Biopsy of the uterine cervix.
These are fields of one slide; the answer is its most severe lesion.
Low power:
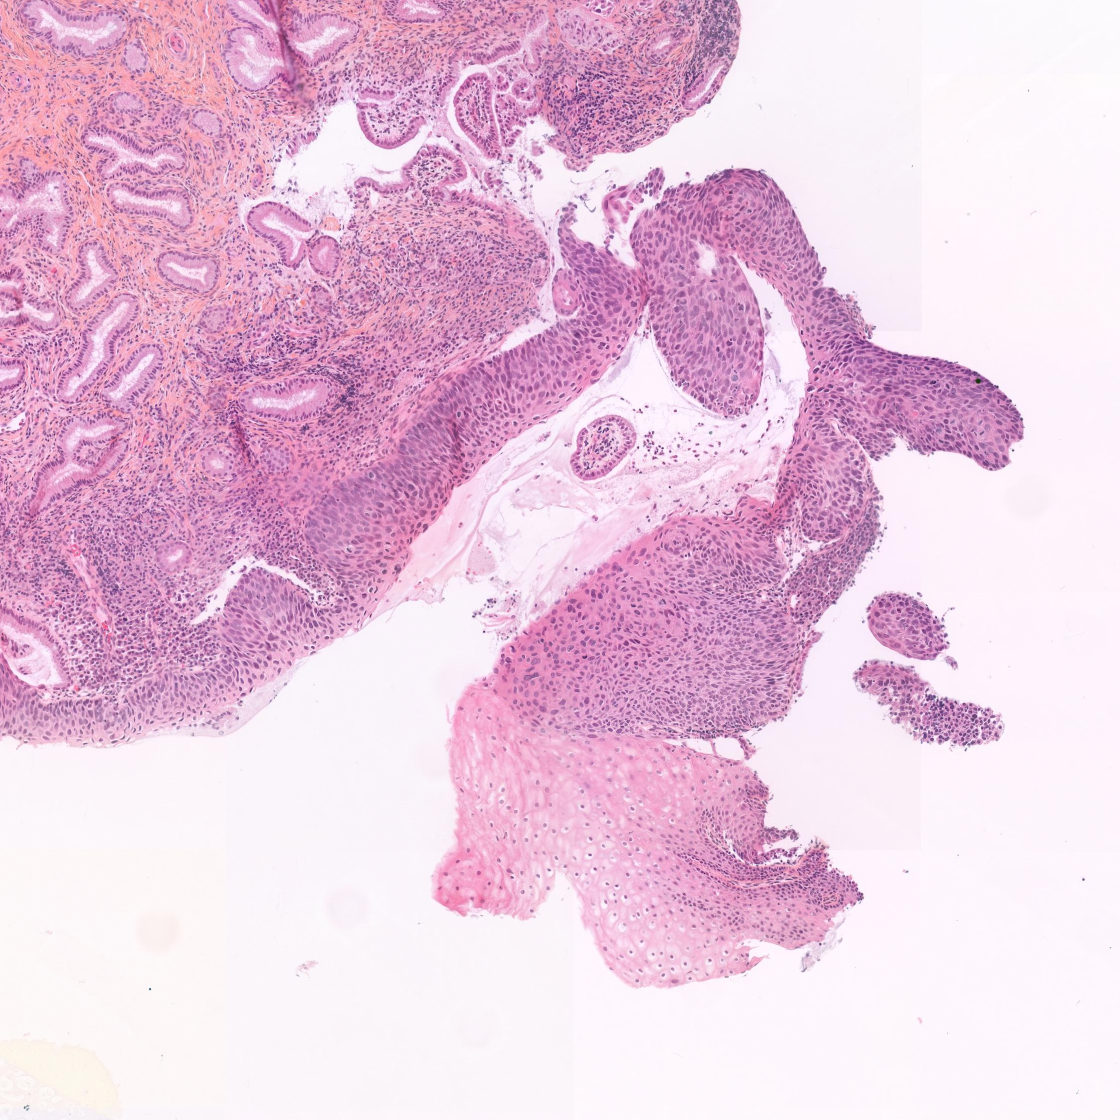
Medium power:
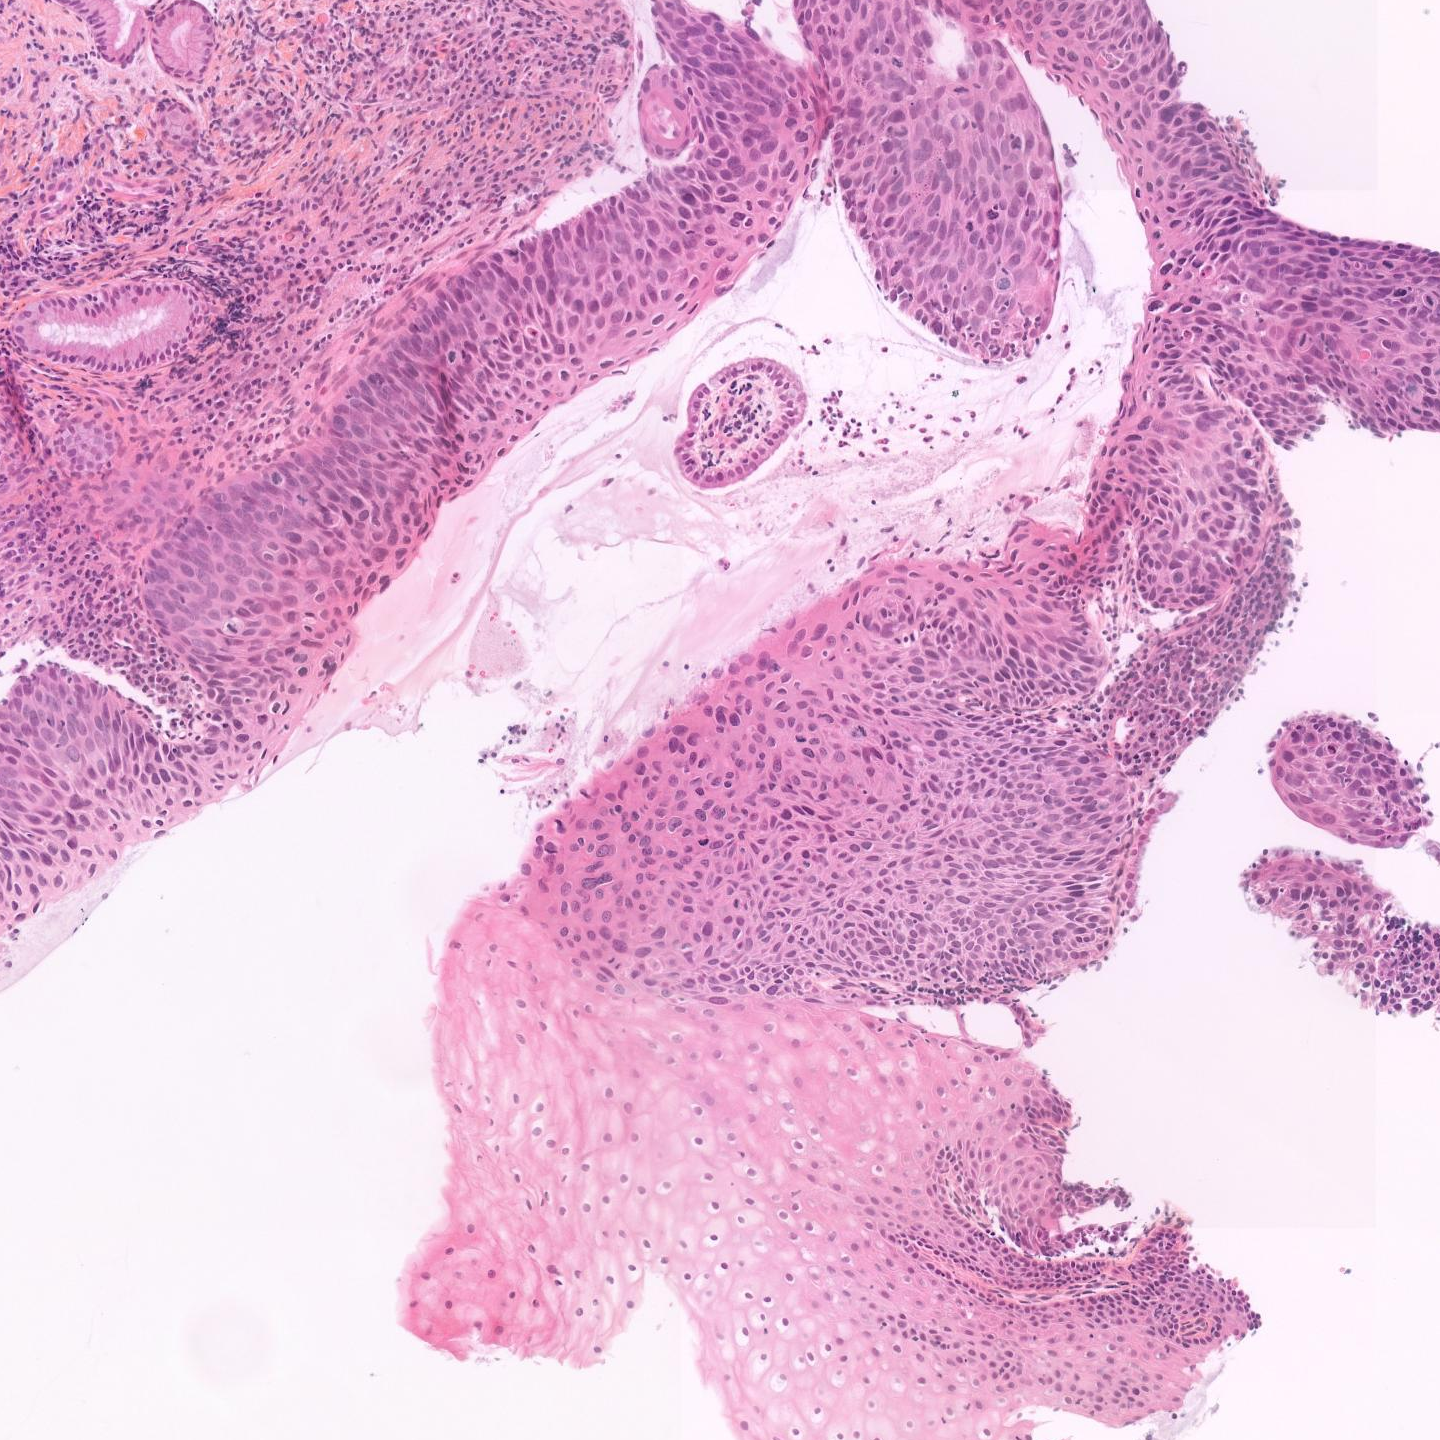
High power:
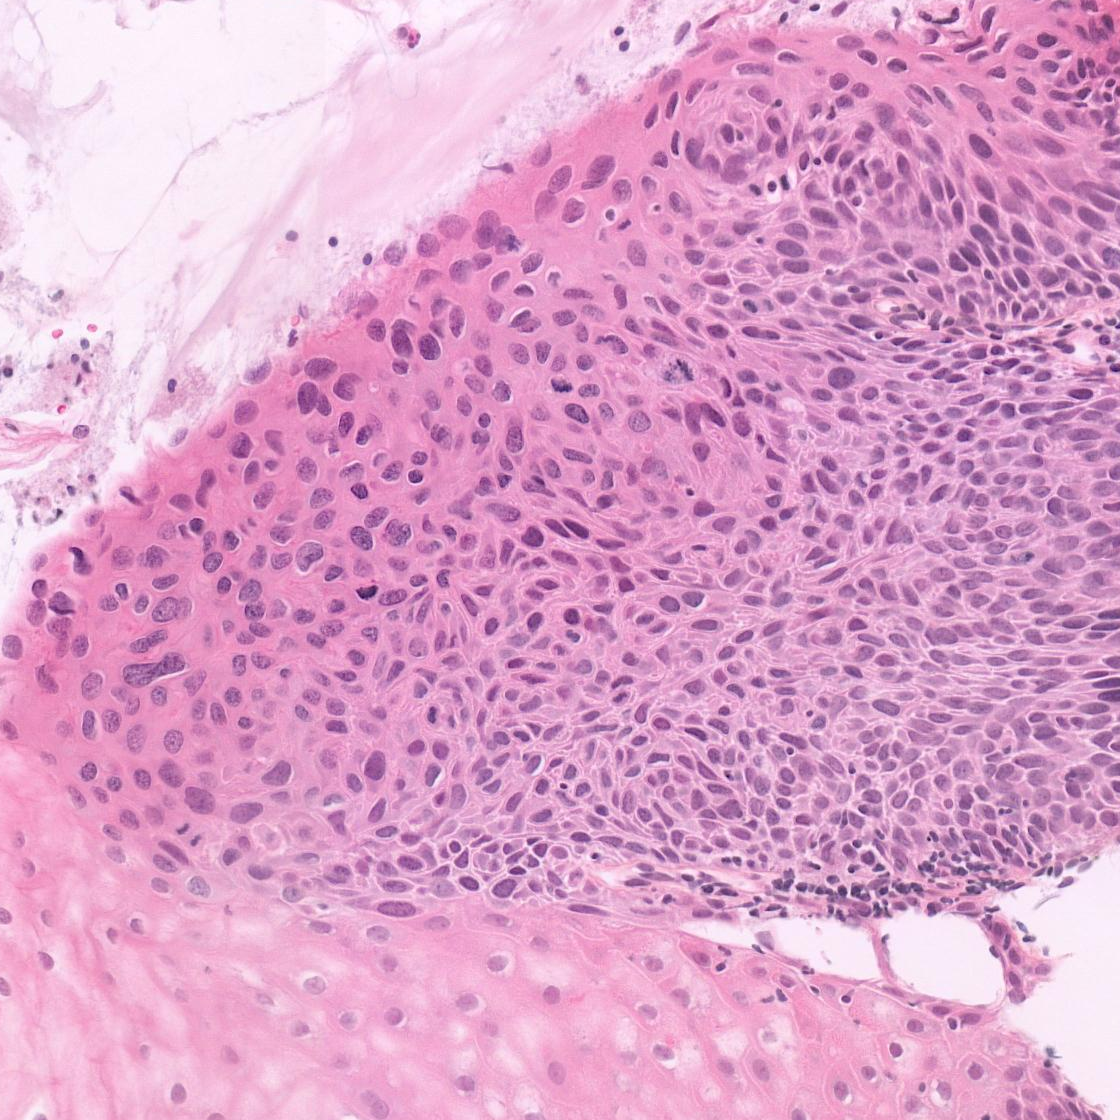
HSIL (high-grade squamous intraepithelial lesion).